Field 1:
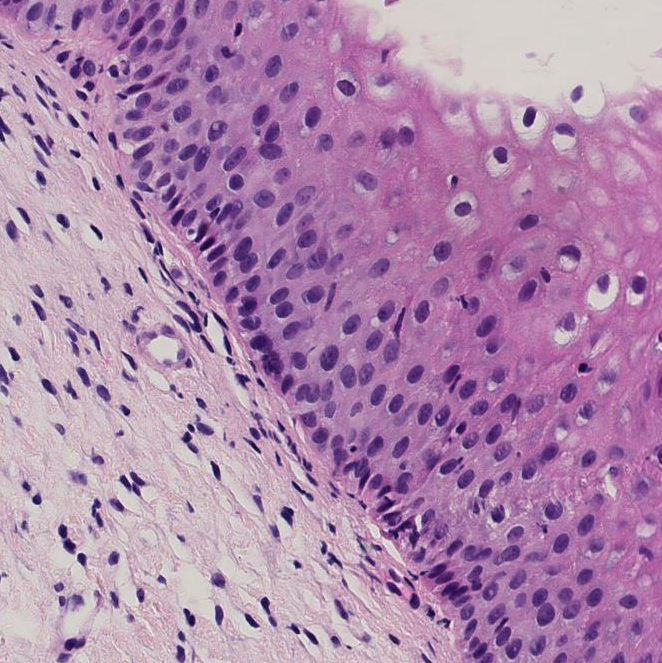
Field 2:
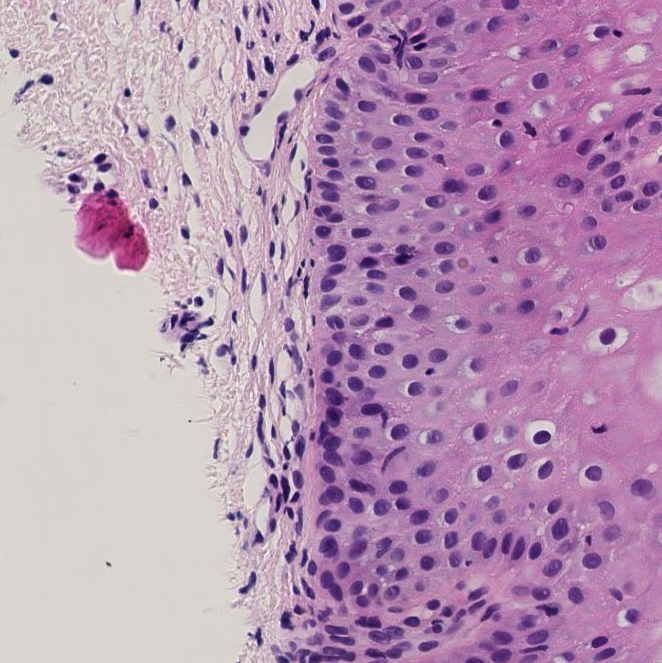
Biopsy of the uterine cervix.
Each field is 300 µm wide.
Field 1: benign (normal or subnormal).
Field 2: benign (normal or subnormal).